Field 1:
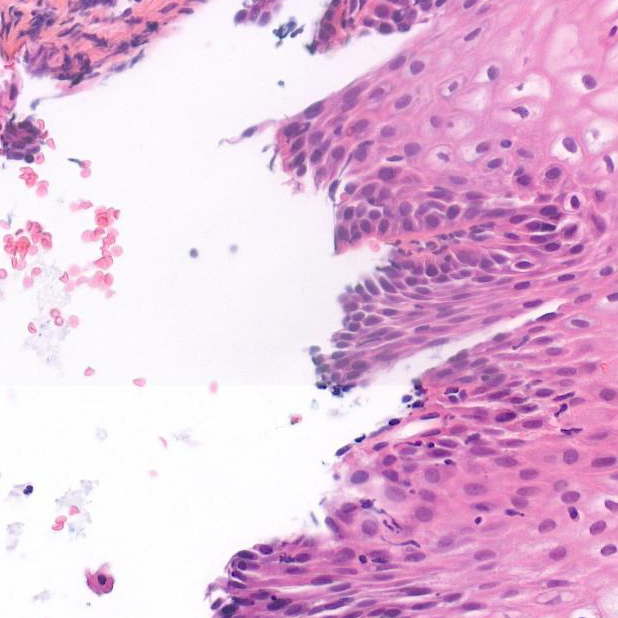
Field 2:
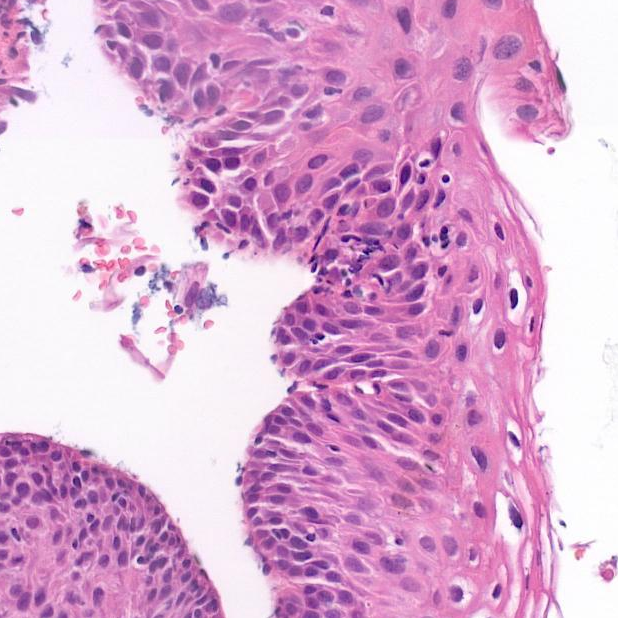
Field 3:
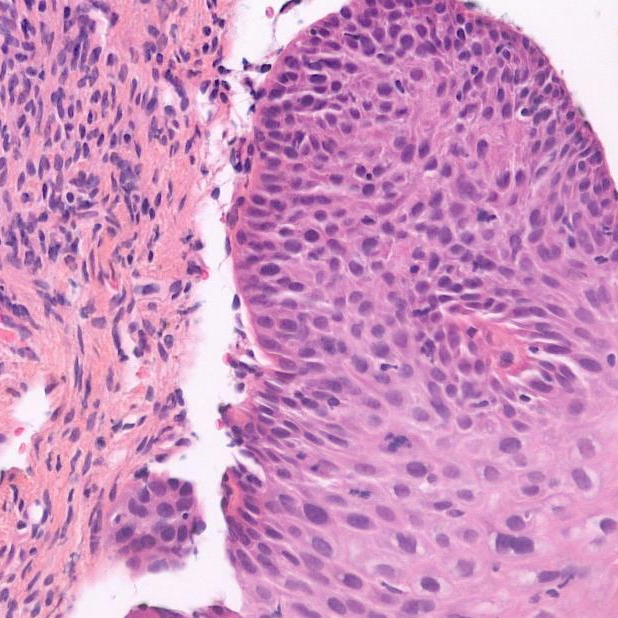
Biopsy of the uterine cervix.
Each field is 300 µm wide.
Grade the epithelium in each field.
Field 1: LSIL (low-grade squamous intraepithelial lesion).
Field 2: LSIL (low-grade squamous intraepithelial lesion).
Field 3: LSIL (low-grade squamous intraepithelial lesion).